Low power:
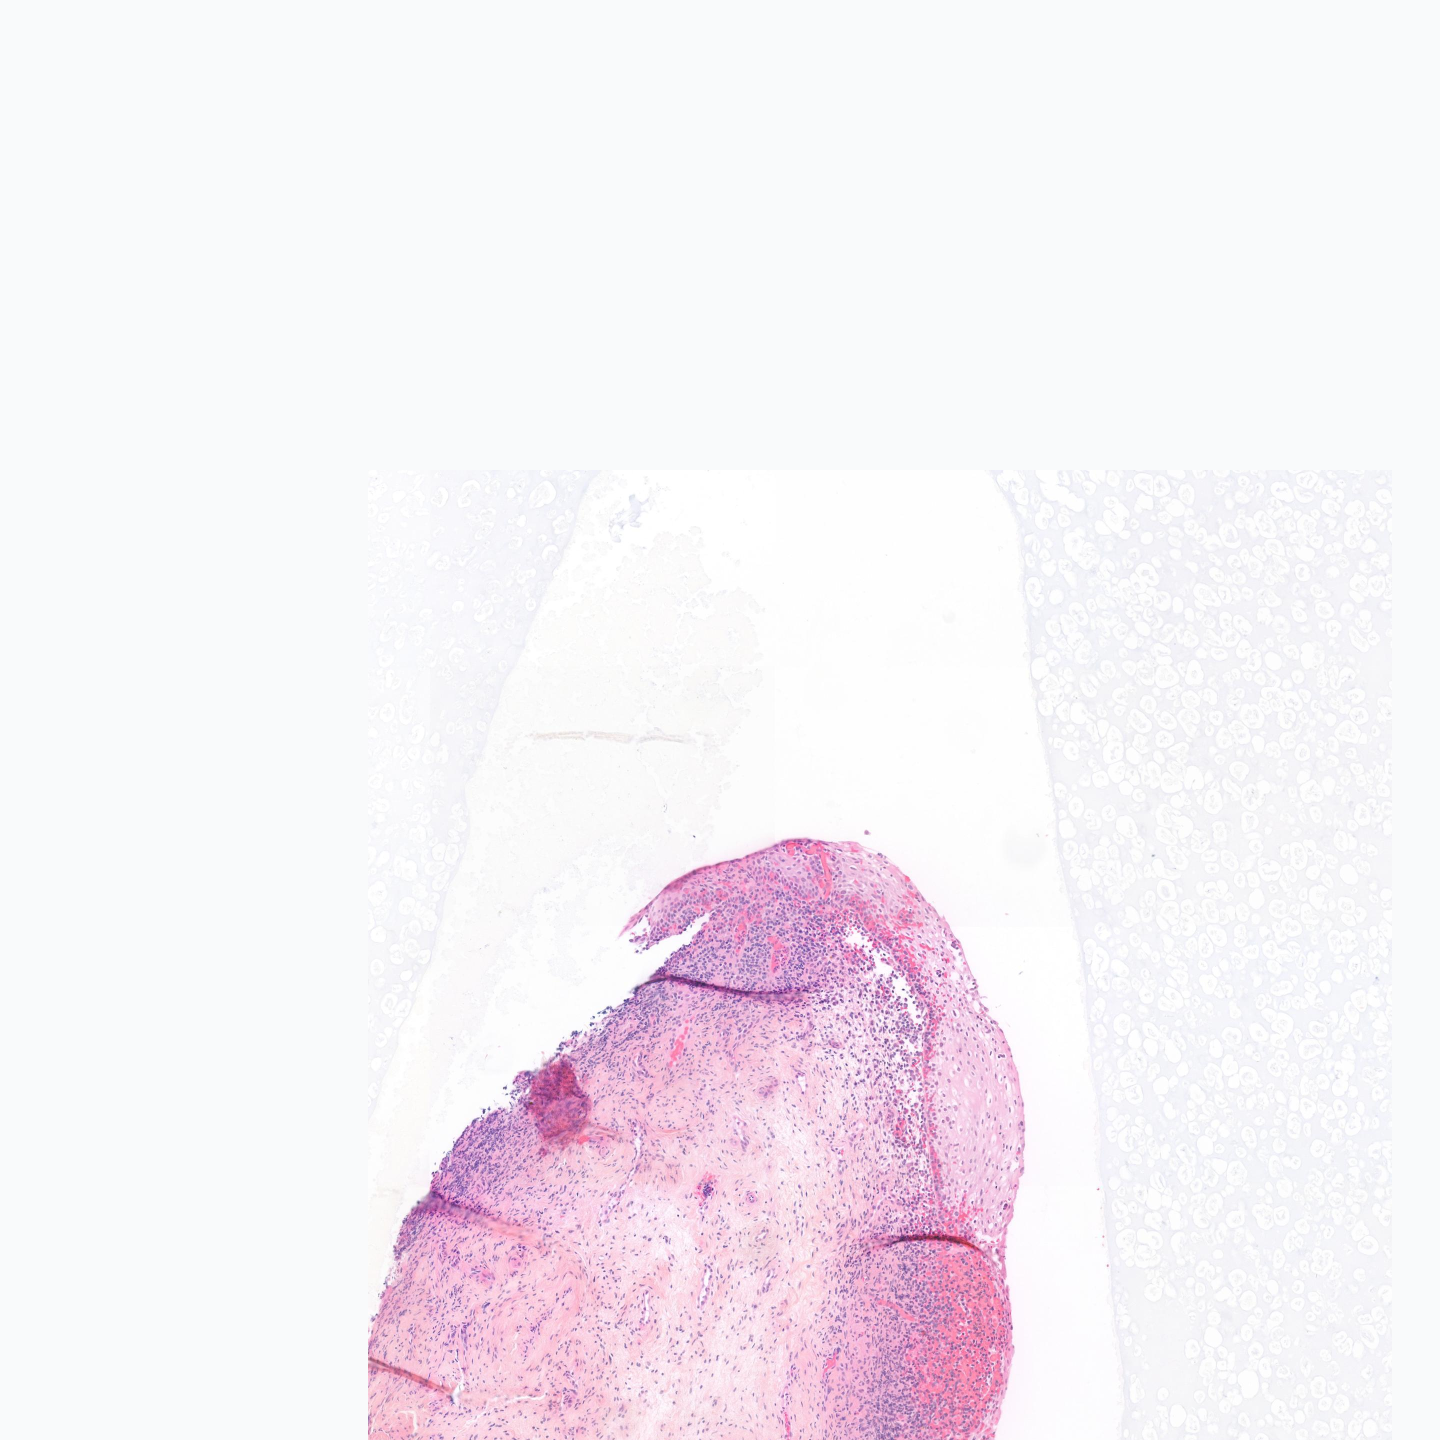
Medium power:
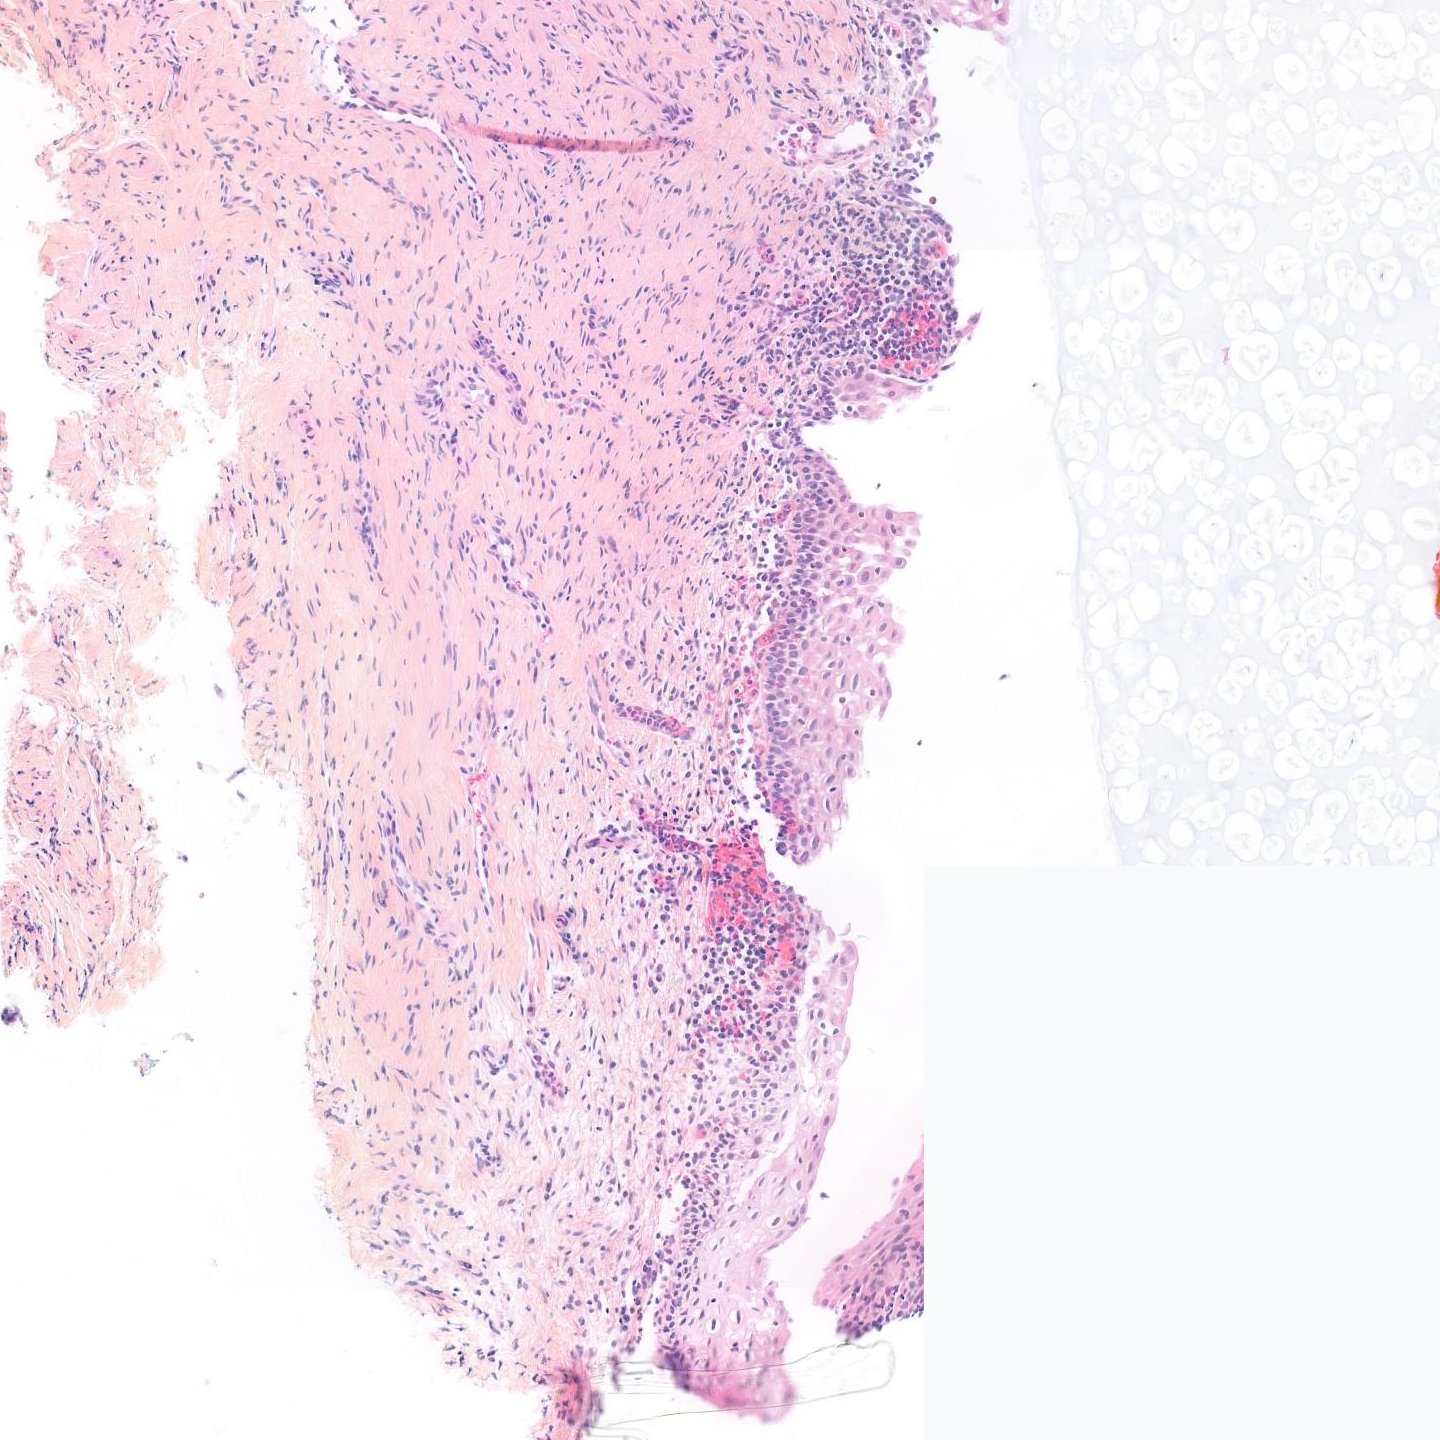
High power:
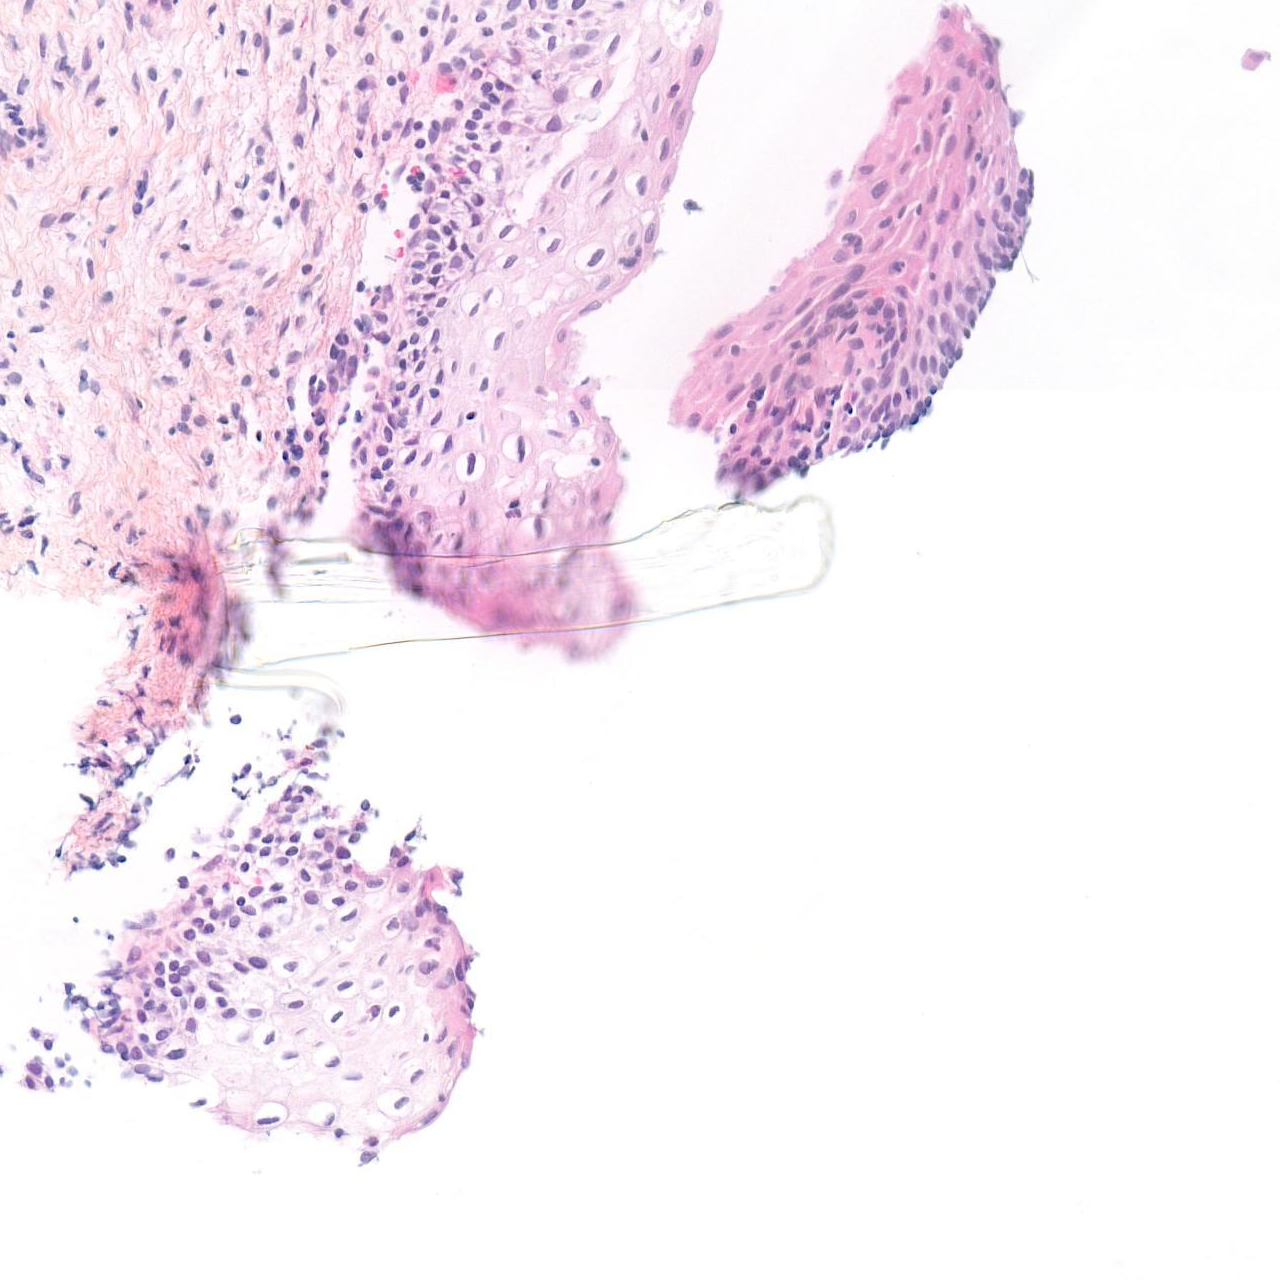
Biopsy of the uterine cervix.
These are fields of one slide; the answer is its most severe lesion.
Most severe finding on the slide: LSIL (low-grade squamous intraepithelial lesion).